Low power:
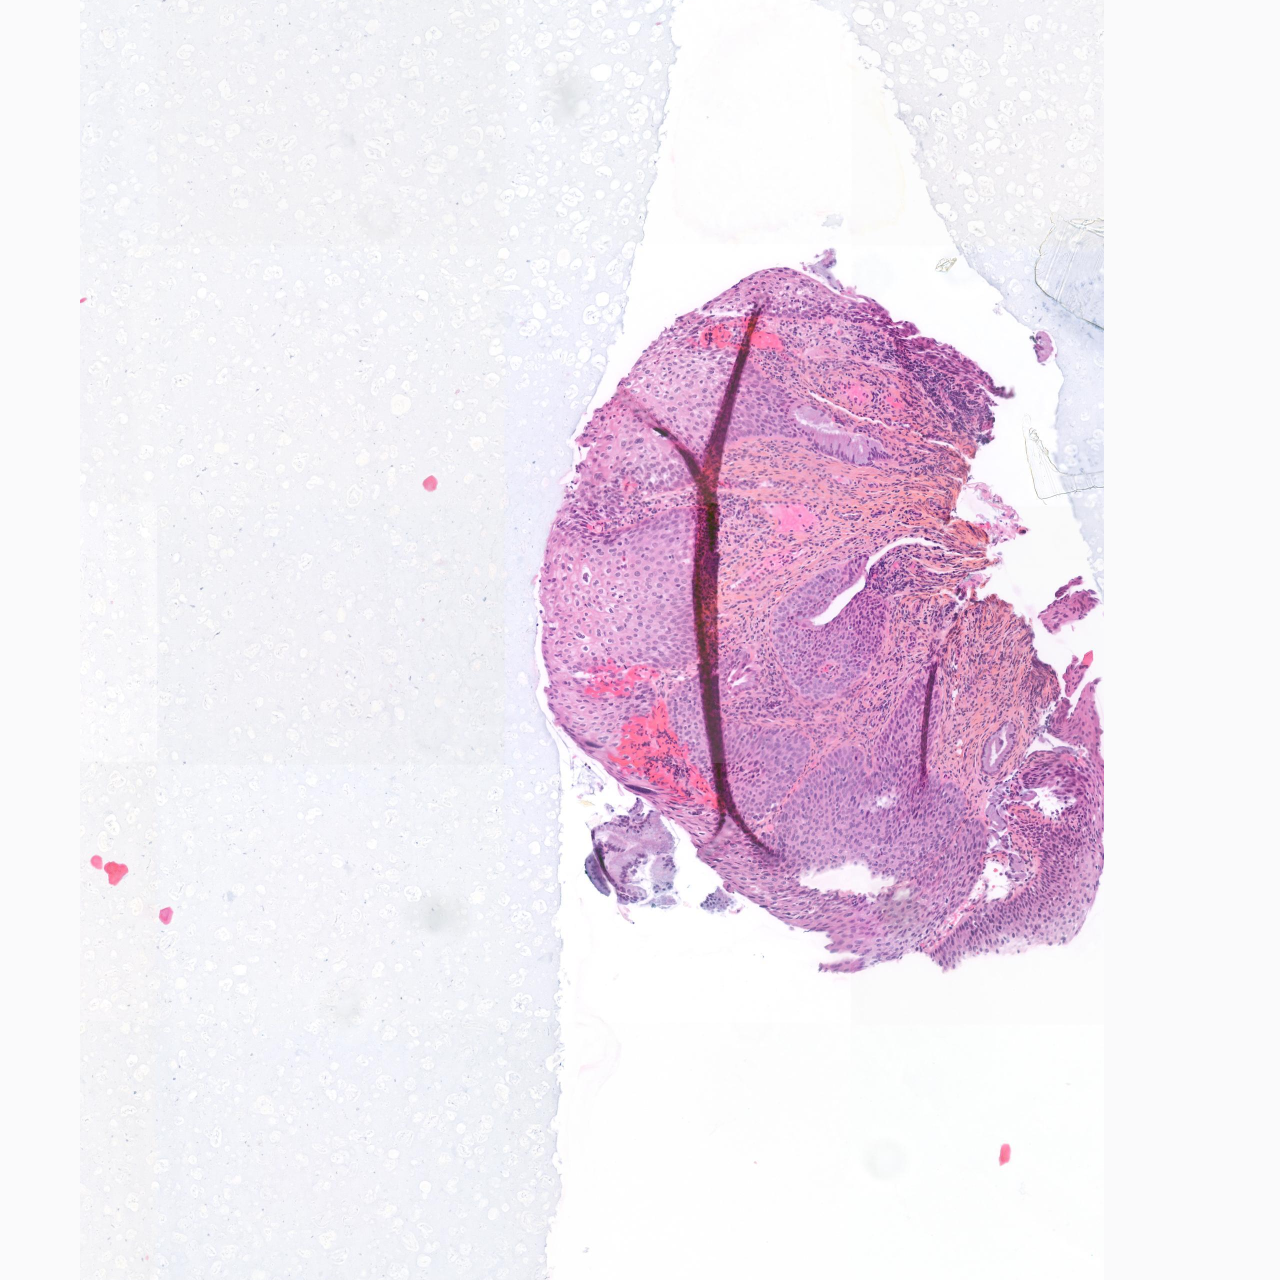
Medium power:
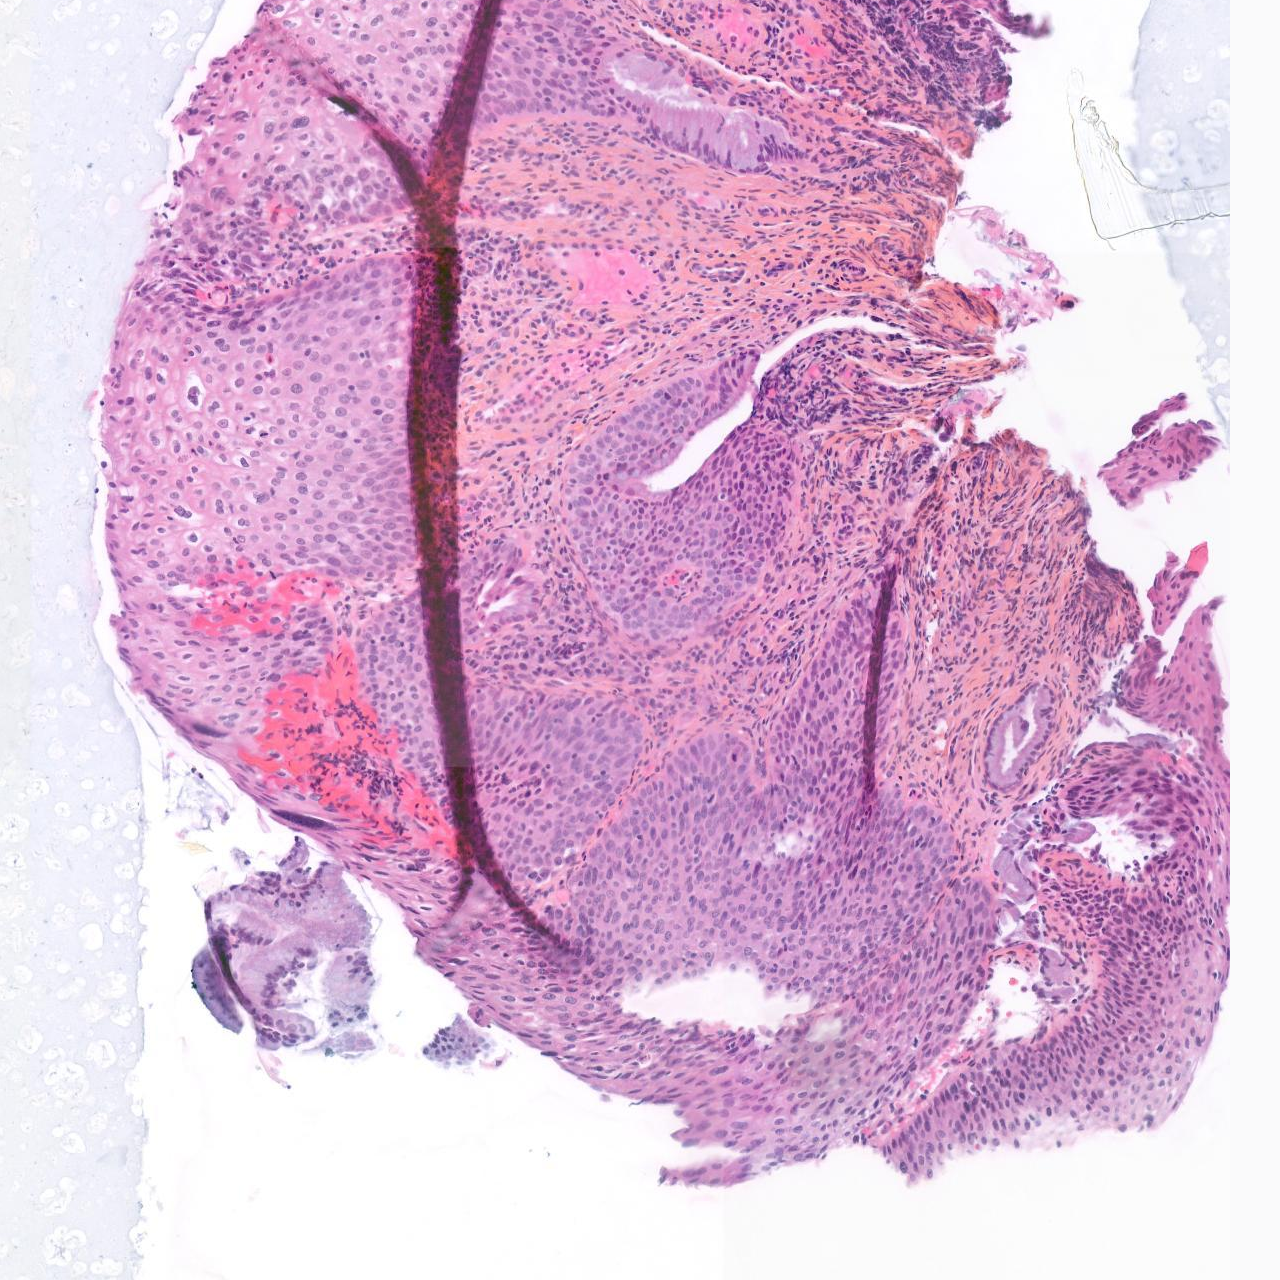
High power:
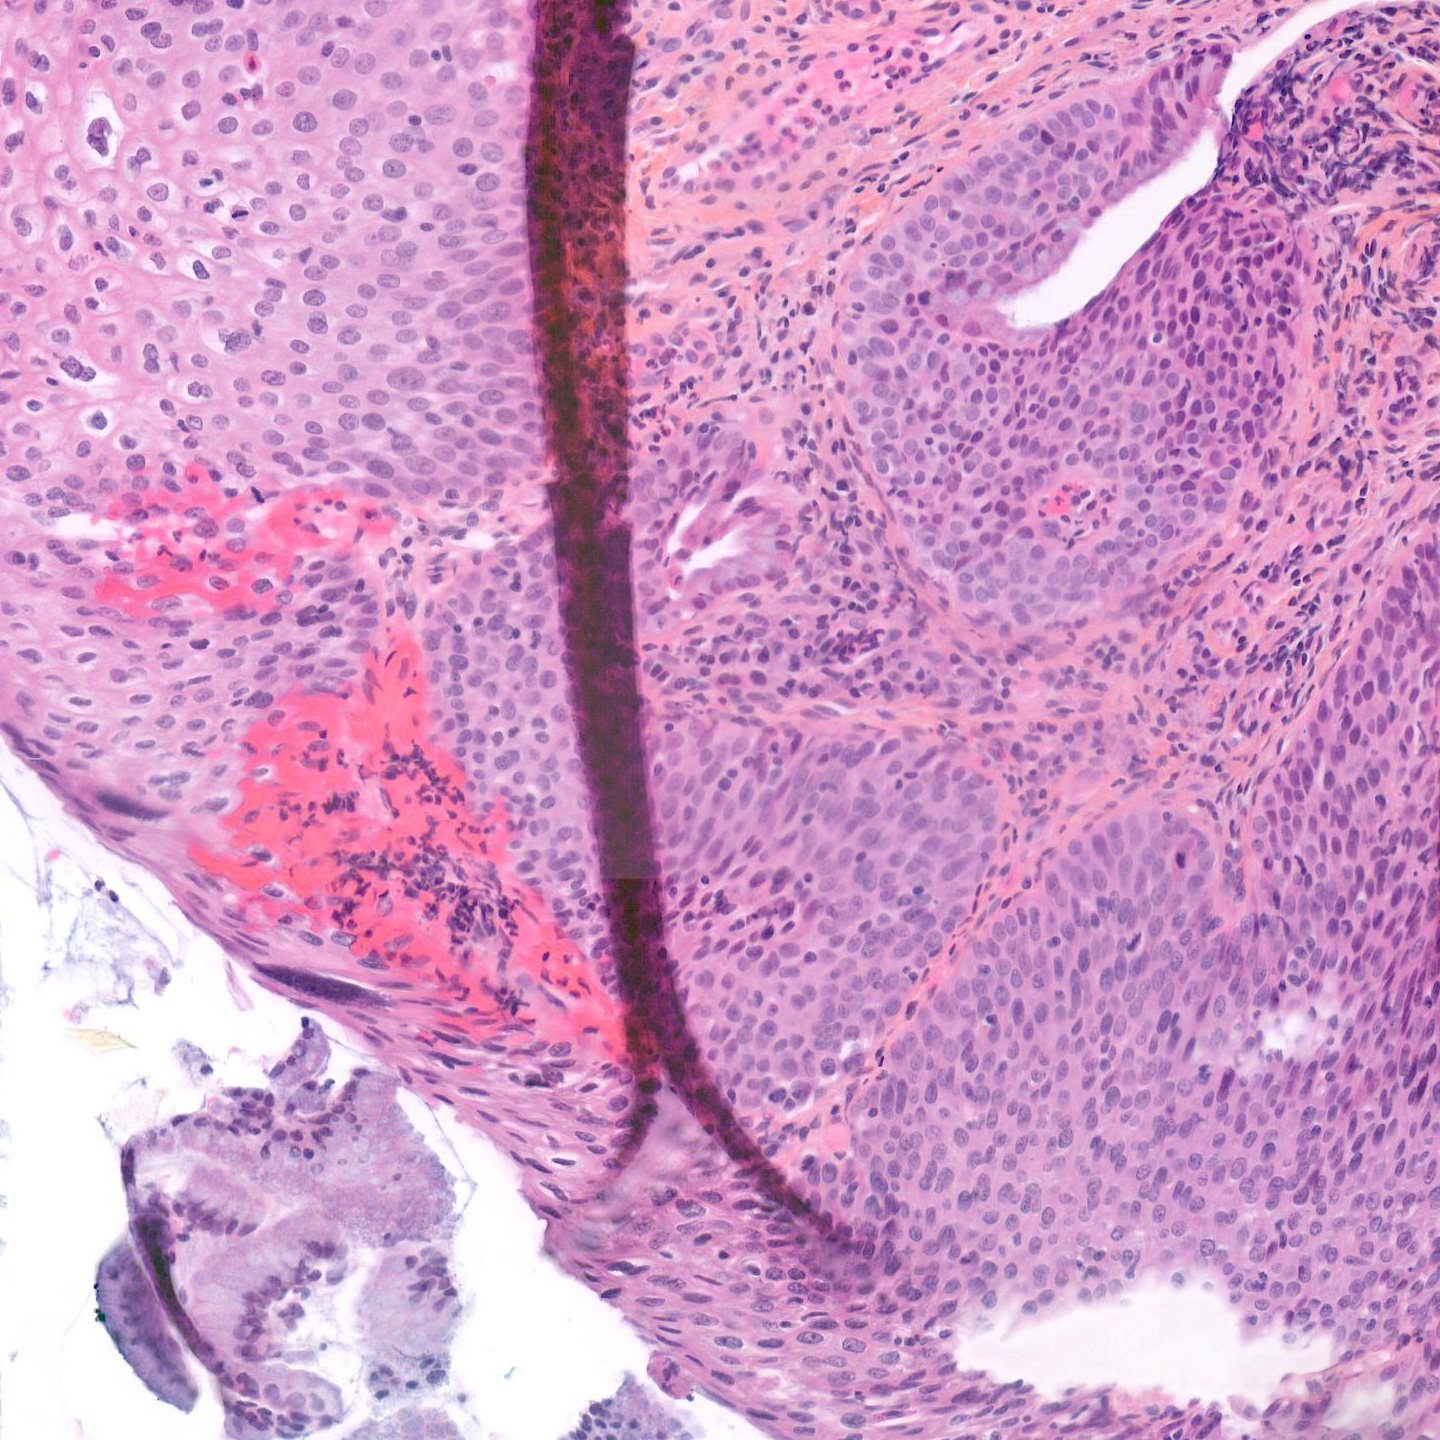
Biopsy of the uterine cervix.
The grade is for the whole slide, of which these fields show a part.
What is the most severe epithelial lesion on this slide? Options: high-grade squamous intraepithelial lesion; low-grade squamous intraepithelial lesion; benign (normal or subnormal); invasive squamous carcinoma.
High-grade squamous intraepithelial lesion.